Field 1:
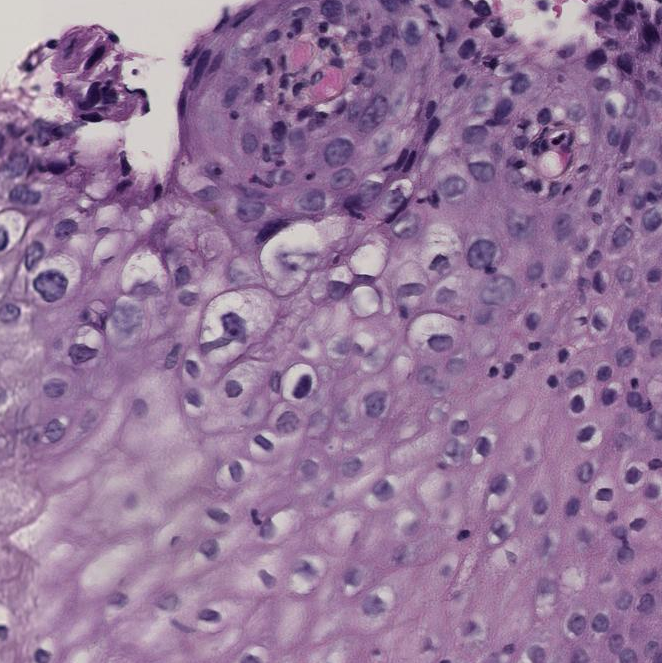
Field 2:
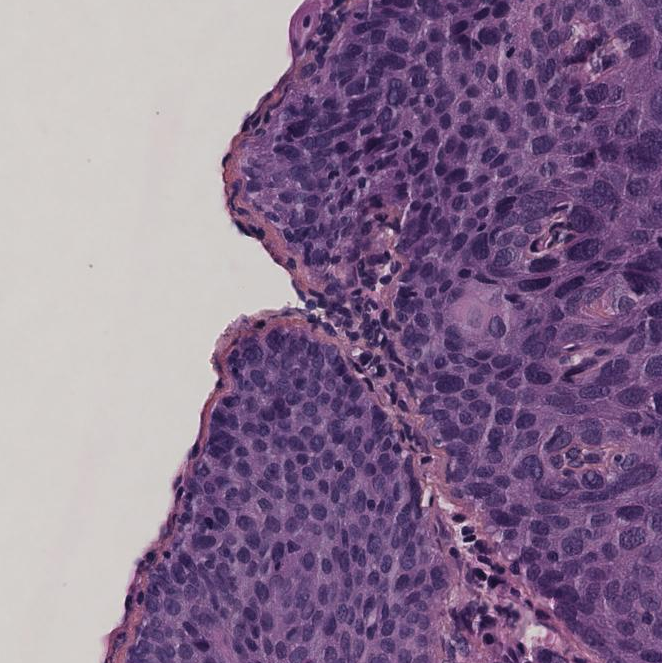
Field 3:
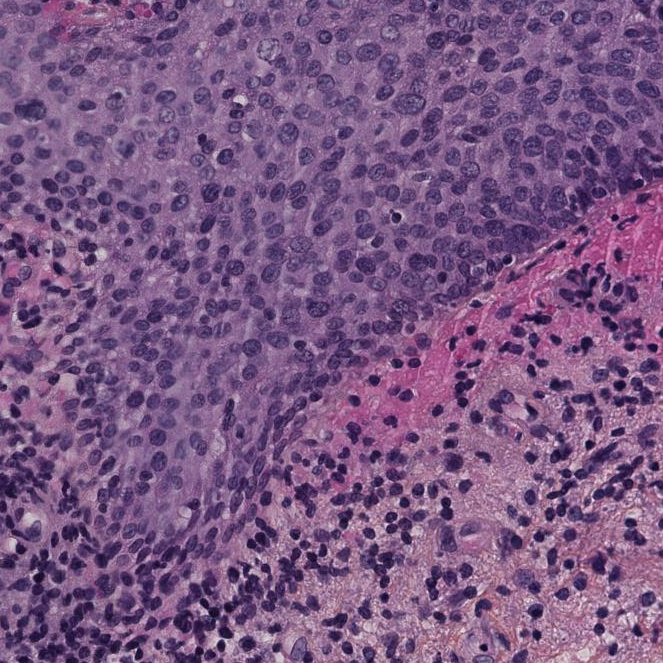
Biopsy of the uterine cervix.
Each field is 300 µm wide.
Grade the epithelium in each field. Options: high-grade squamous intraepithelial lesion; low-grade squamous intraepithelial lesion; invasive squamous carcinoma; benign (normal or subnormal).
Field 1: low-grade squamous intraepithelial lesion.
Field 2: high-grade squamous intraepithelial lesion.
Field 3: high-grade squamous intraepithelial lesion.